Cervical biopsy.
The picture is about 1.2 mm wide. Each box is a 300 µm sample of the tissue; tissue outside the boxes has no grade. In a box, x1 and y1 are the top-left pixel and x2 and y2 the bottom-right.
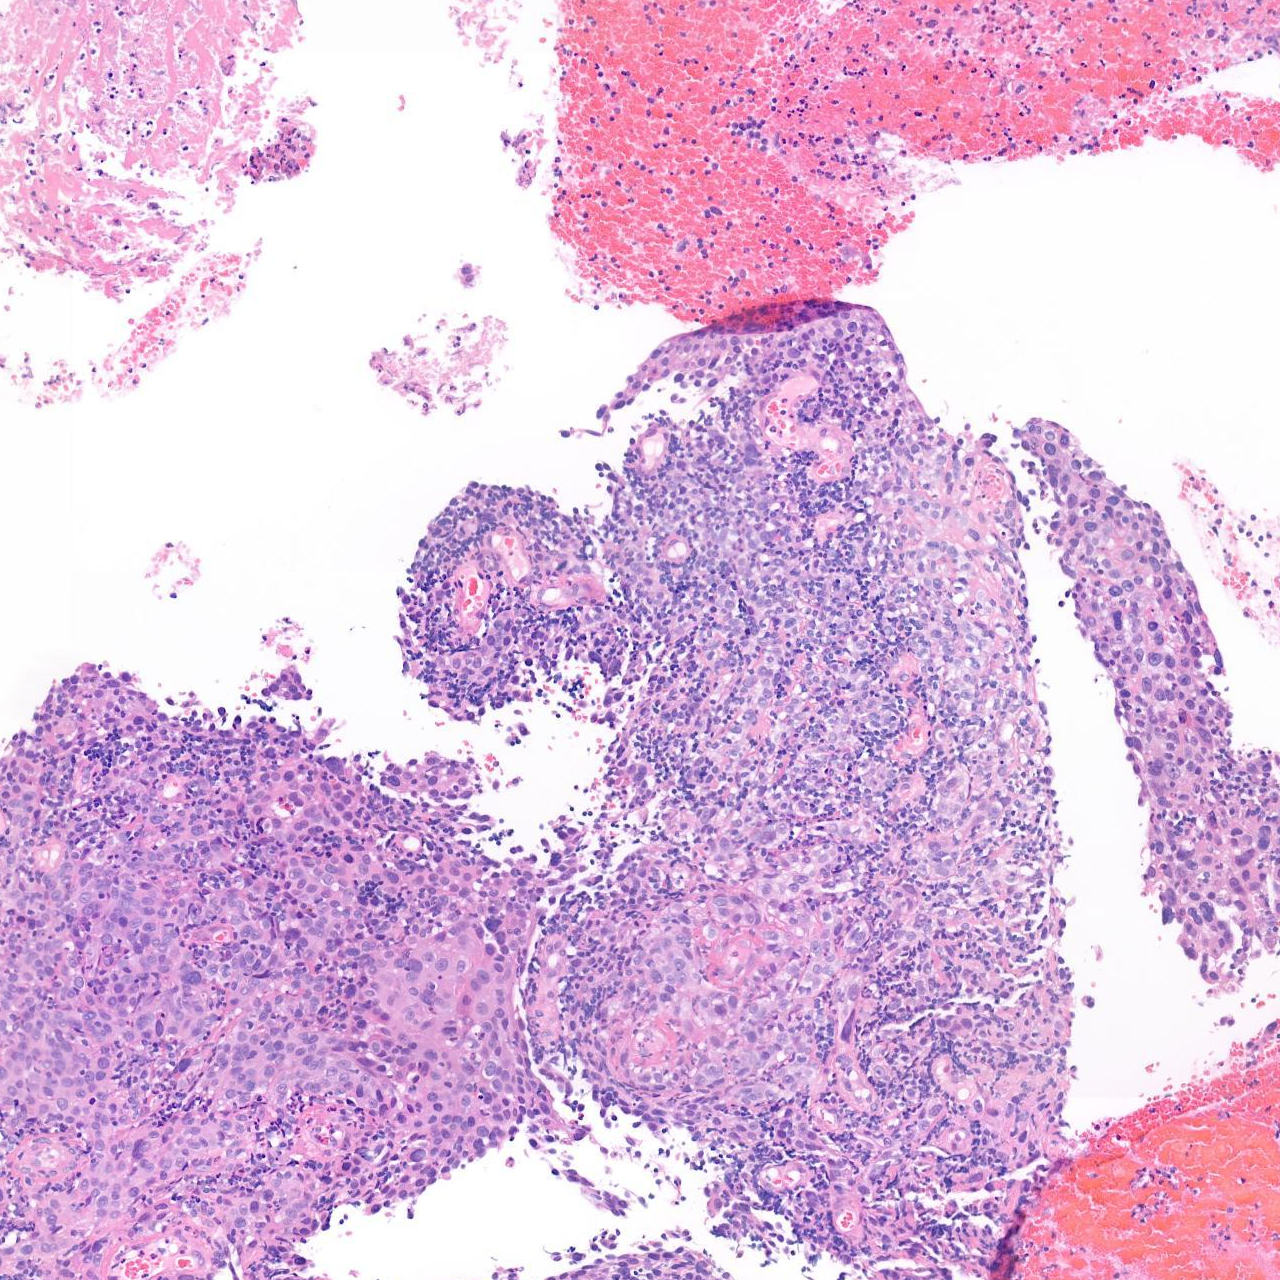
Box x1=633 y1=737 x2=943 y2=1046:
Invasive squamous carcinoma.
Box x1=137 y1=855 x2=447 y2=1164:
Invasive squamous carcinoma.